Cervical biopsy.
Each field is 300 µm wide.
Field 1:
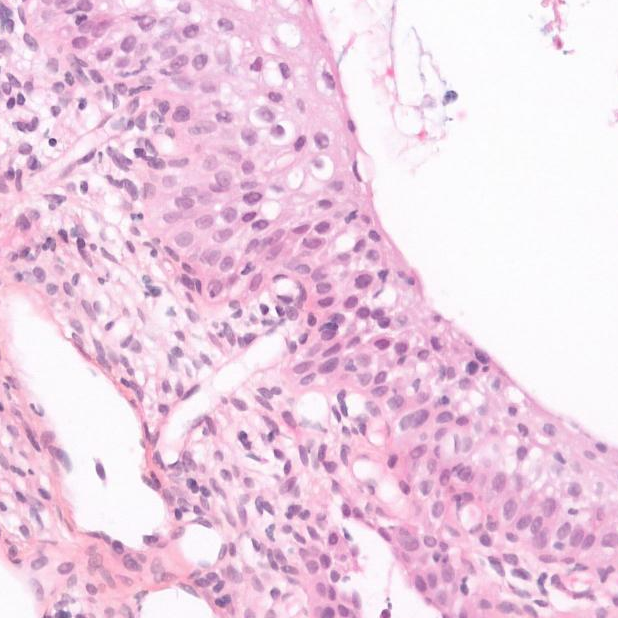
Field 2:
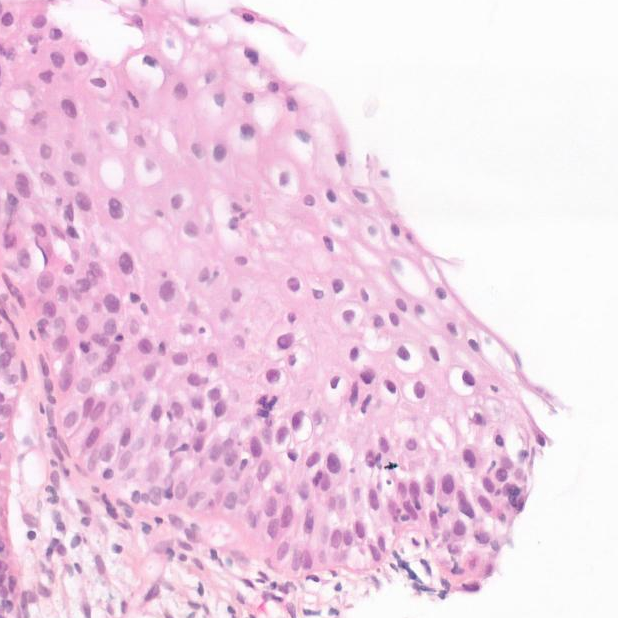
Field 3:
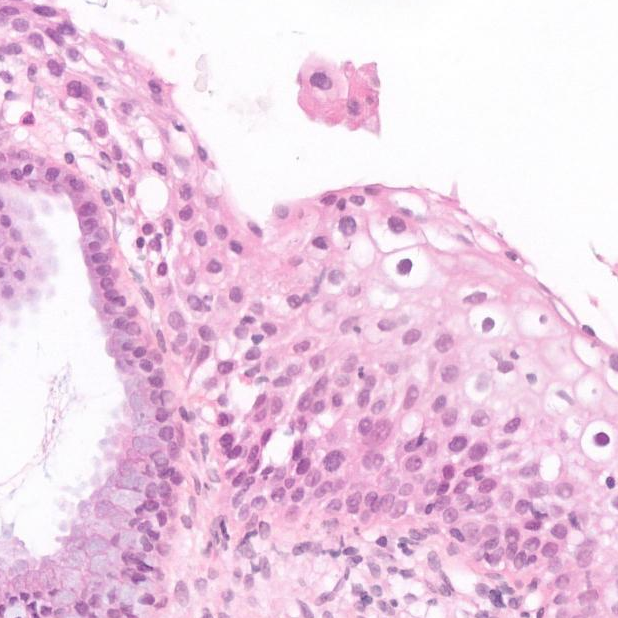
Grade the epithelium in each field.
Field 1: benign.
Field 2: benign.
Field 3: benign.